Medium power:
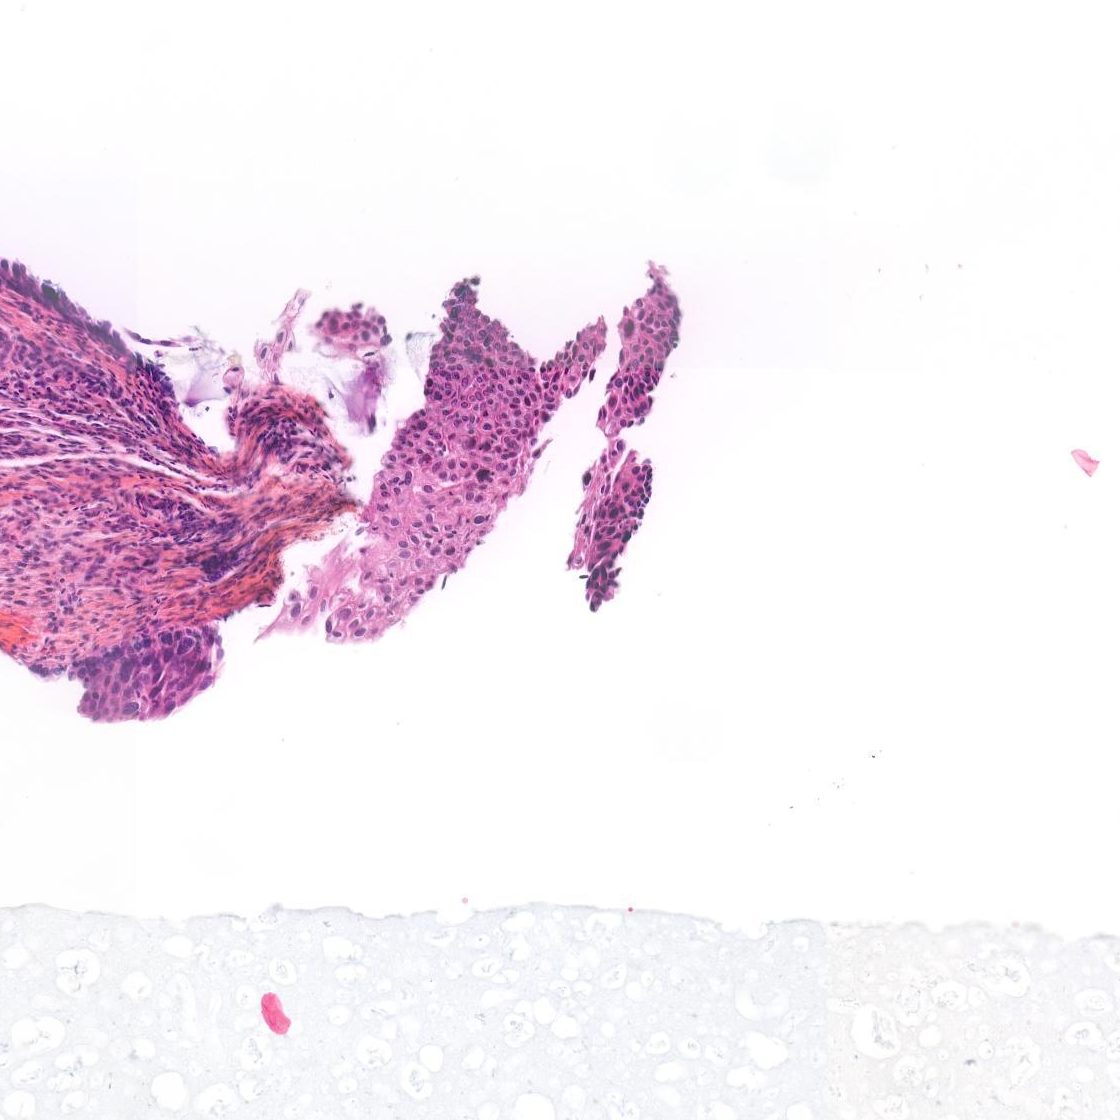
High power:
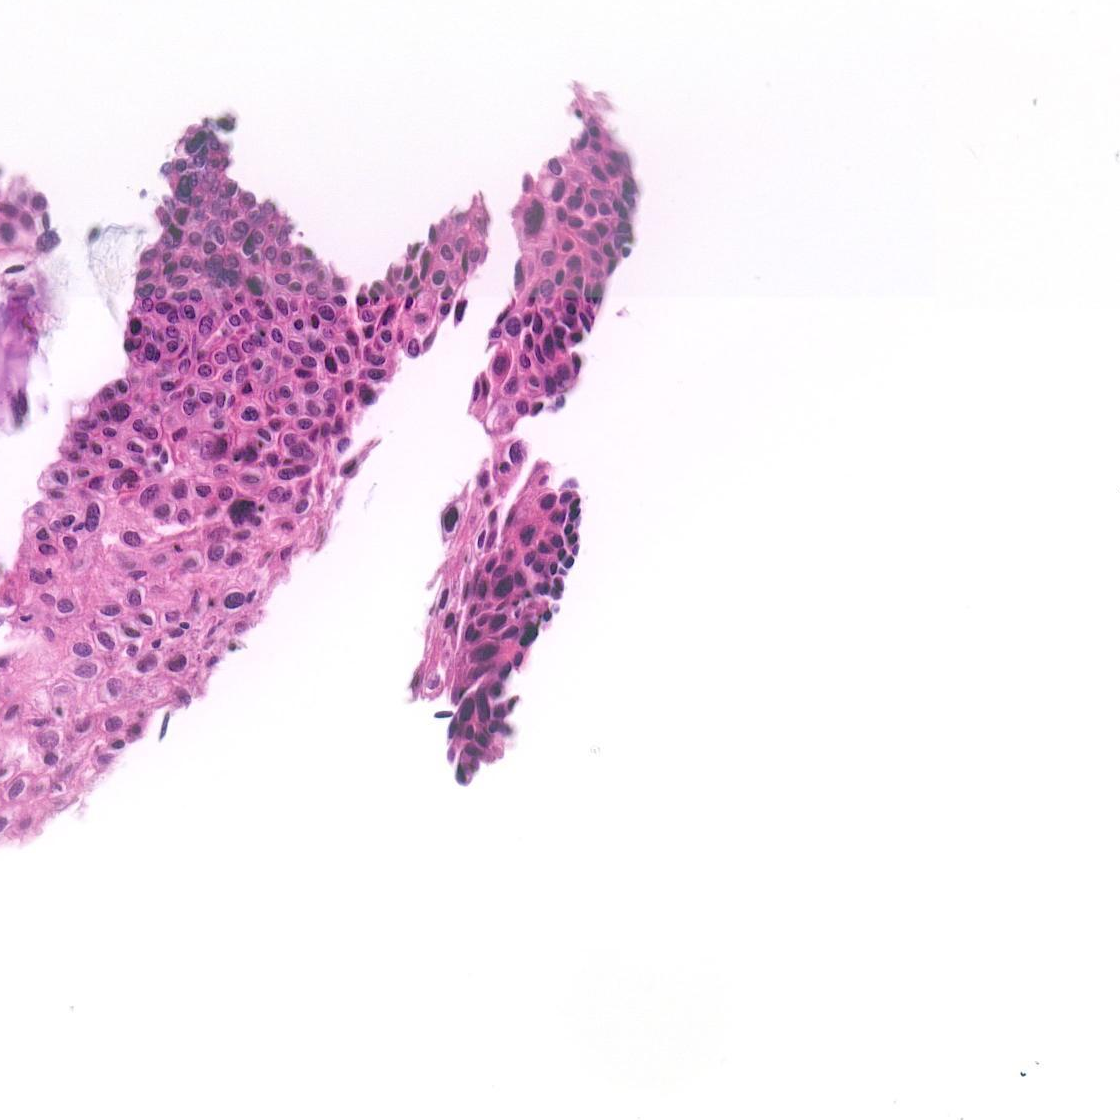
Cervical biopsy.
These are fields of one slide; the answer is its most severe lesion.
Most severe finding on the slide: HSIL (high-grade squamous intraepithelial lesion).